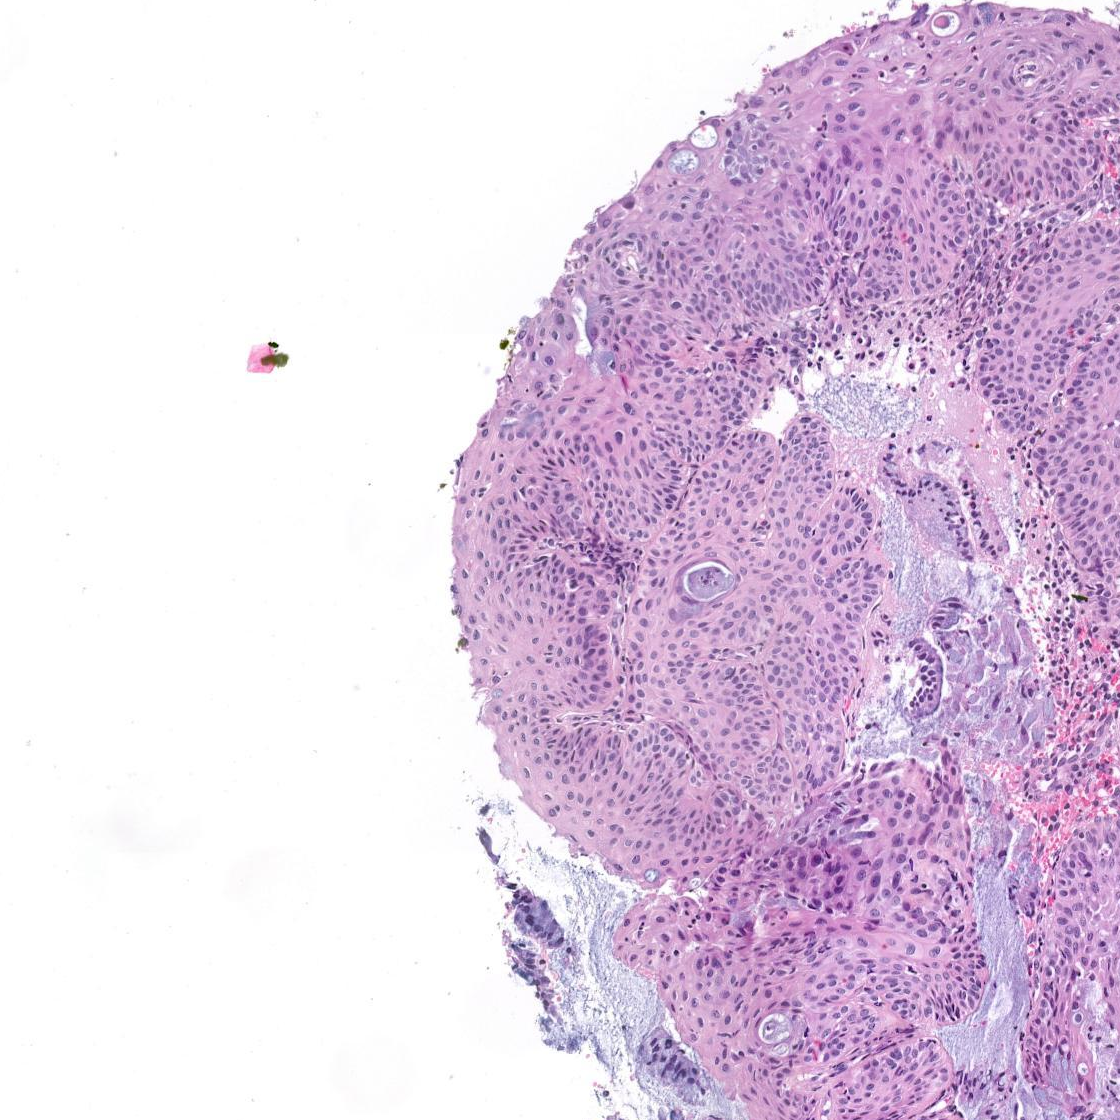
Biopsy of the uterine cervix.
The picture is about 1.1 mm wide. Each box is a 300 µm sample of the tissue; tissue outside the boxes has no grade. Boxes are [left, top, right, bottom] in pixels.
Benign: [567, 127, 877, 436]; [605, 557, 915, 866]